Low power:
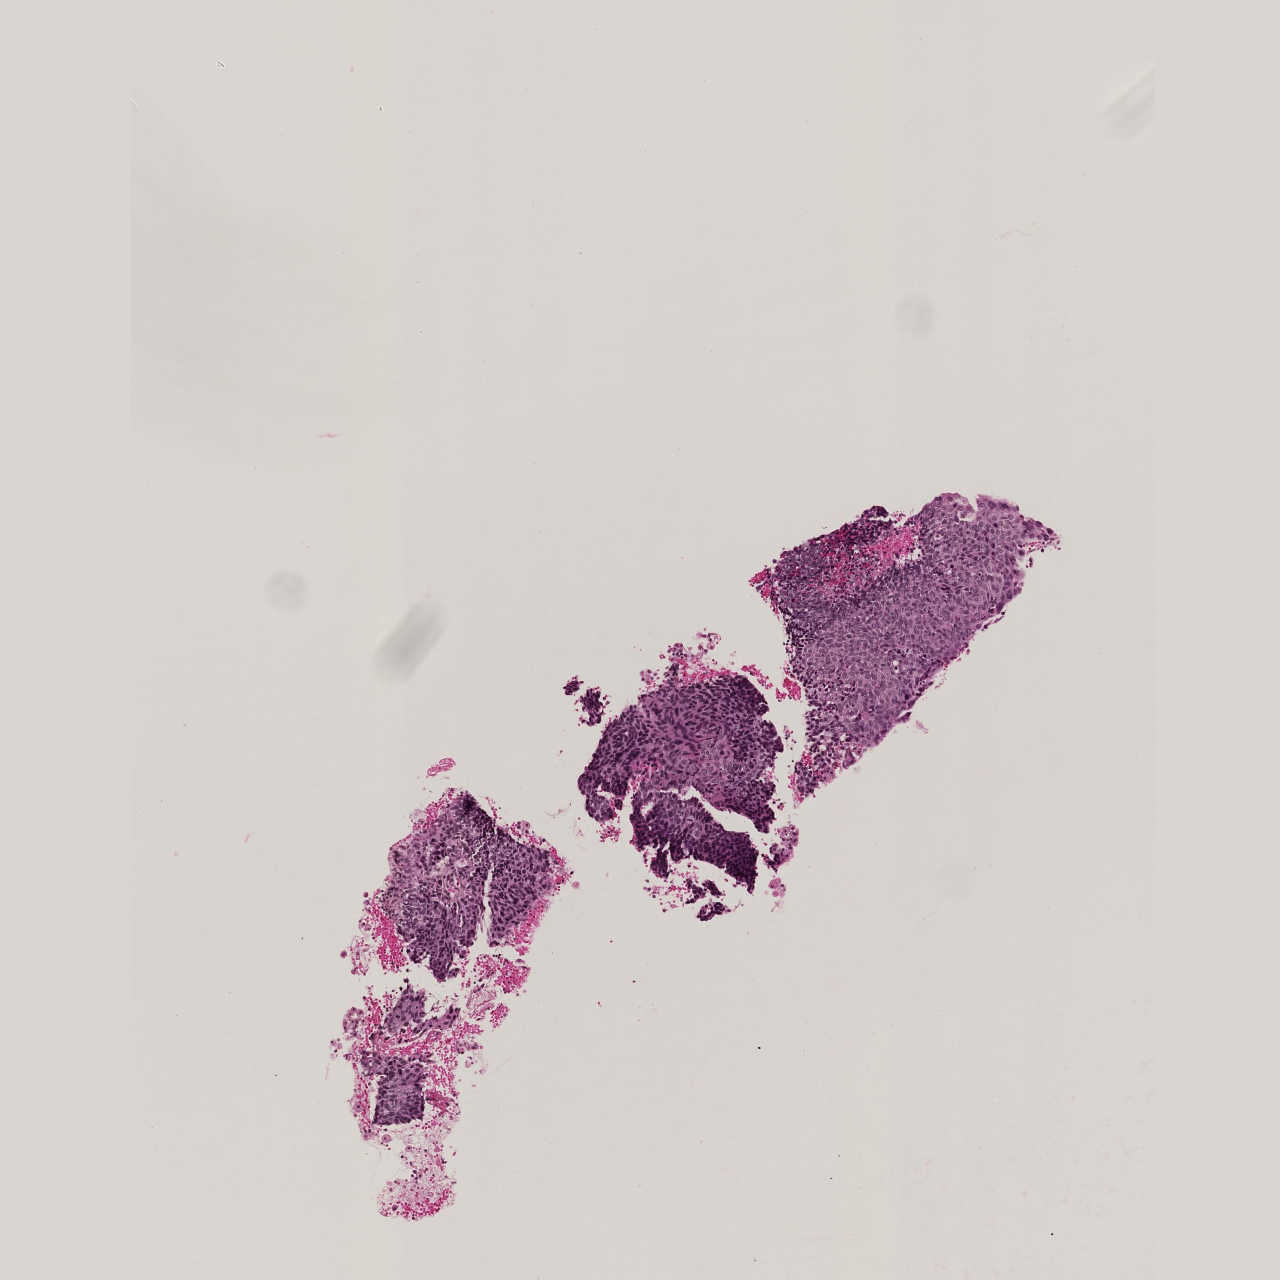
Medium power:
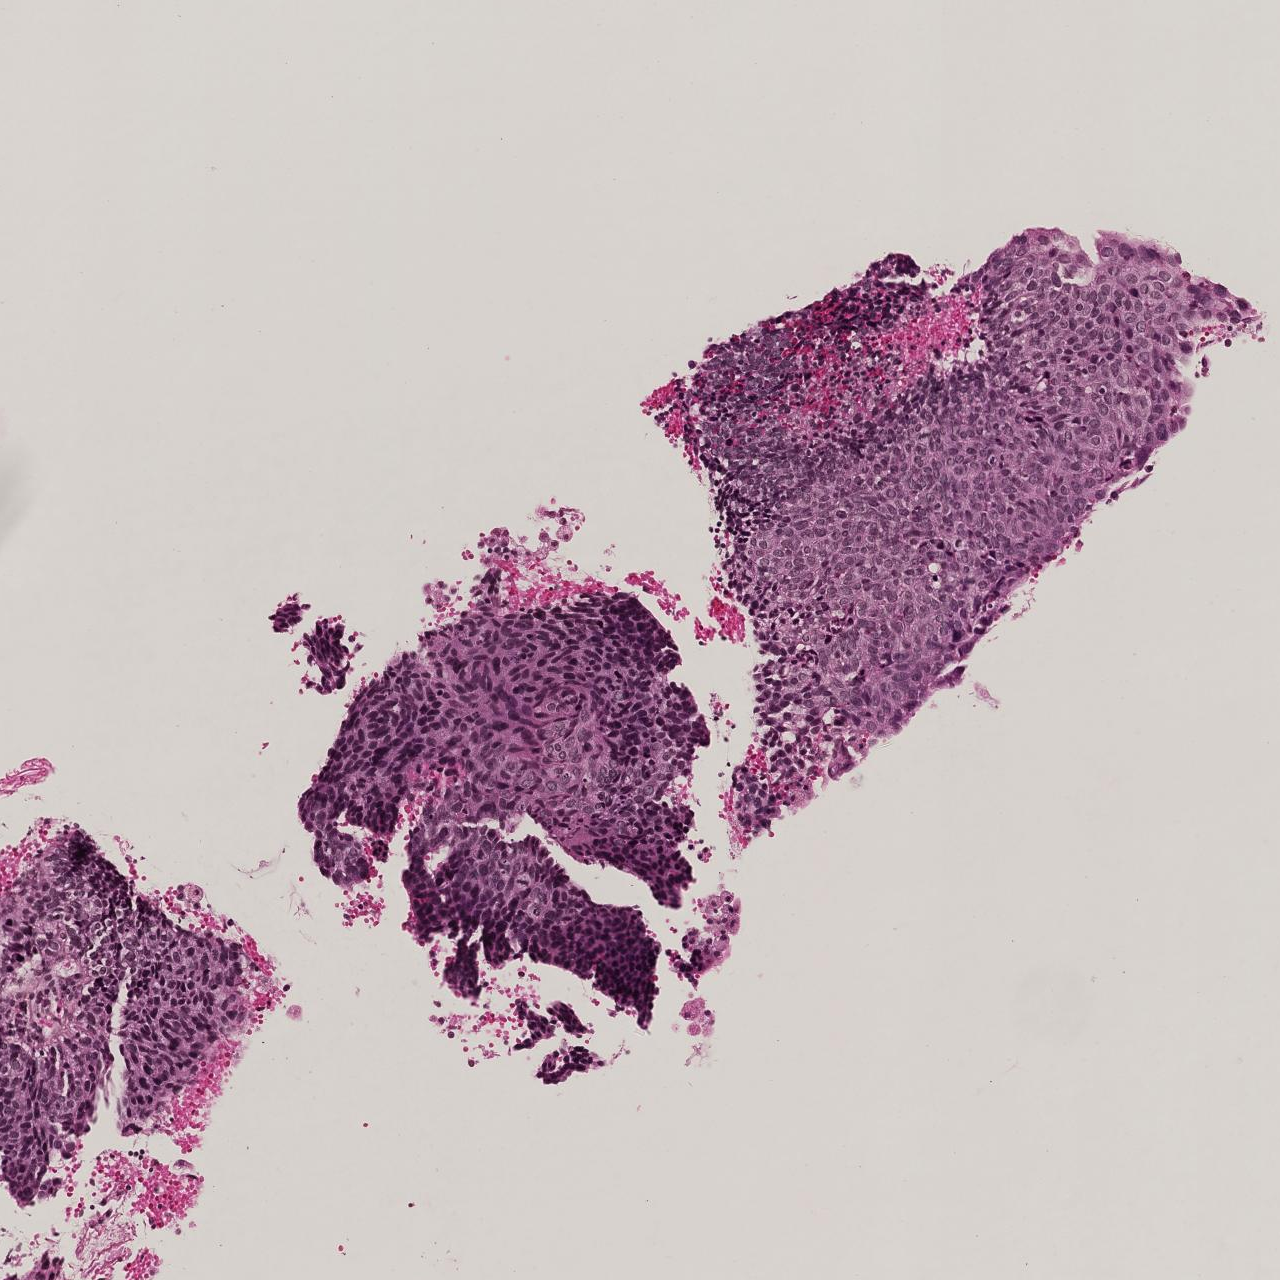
Cervical biopsy.
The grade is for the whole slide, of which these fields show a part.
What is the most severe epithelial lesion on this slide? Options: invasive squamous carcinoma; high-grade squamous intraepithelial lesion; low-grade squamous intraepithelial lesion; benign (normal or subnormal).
High-grade squamous intraepithelial lesion.